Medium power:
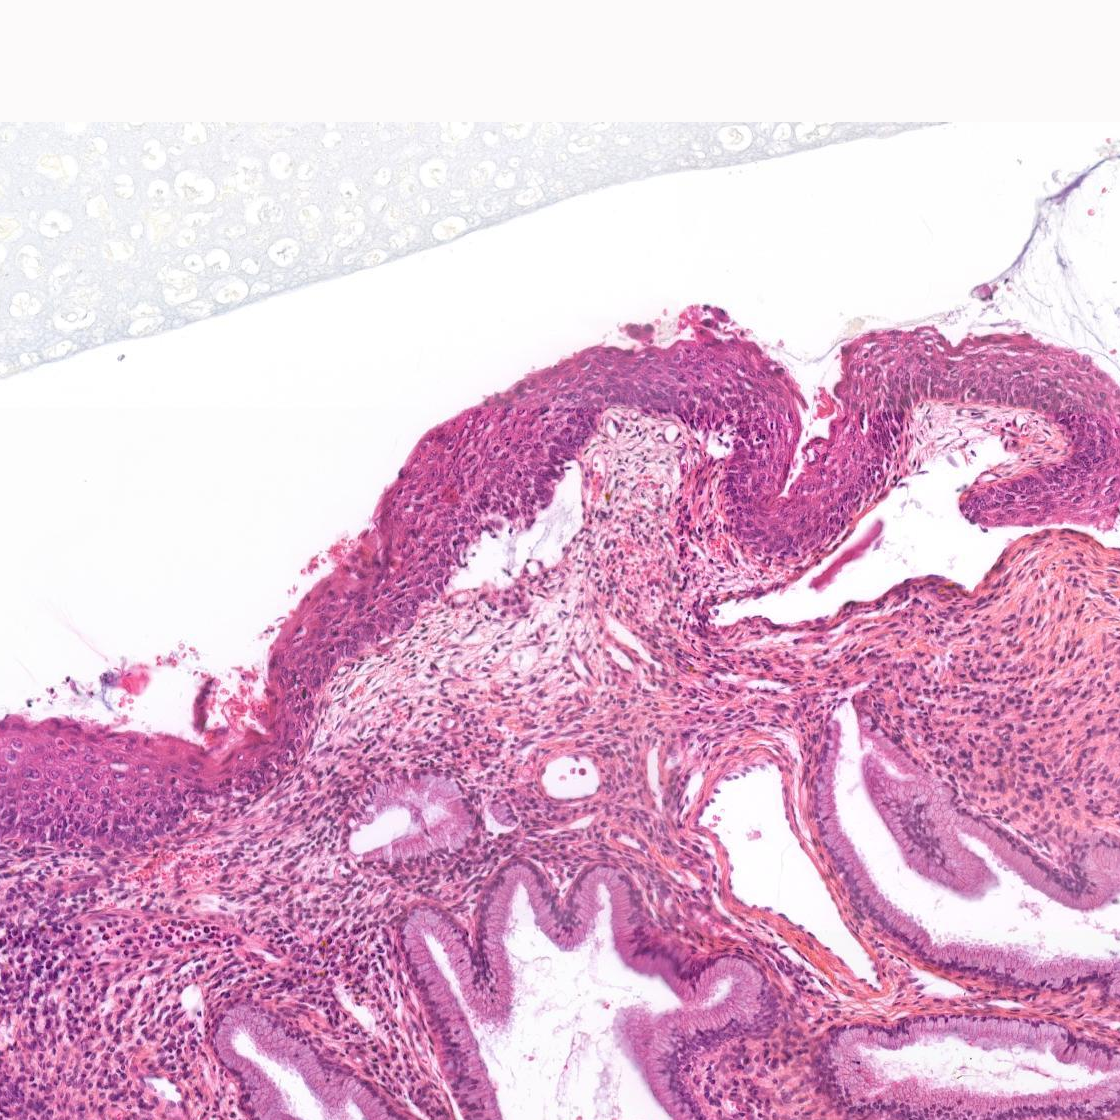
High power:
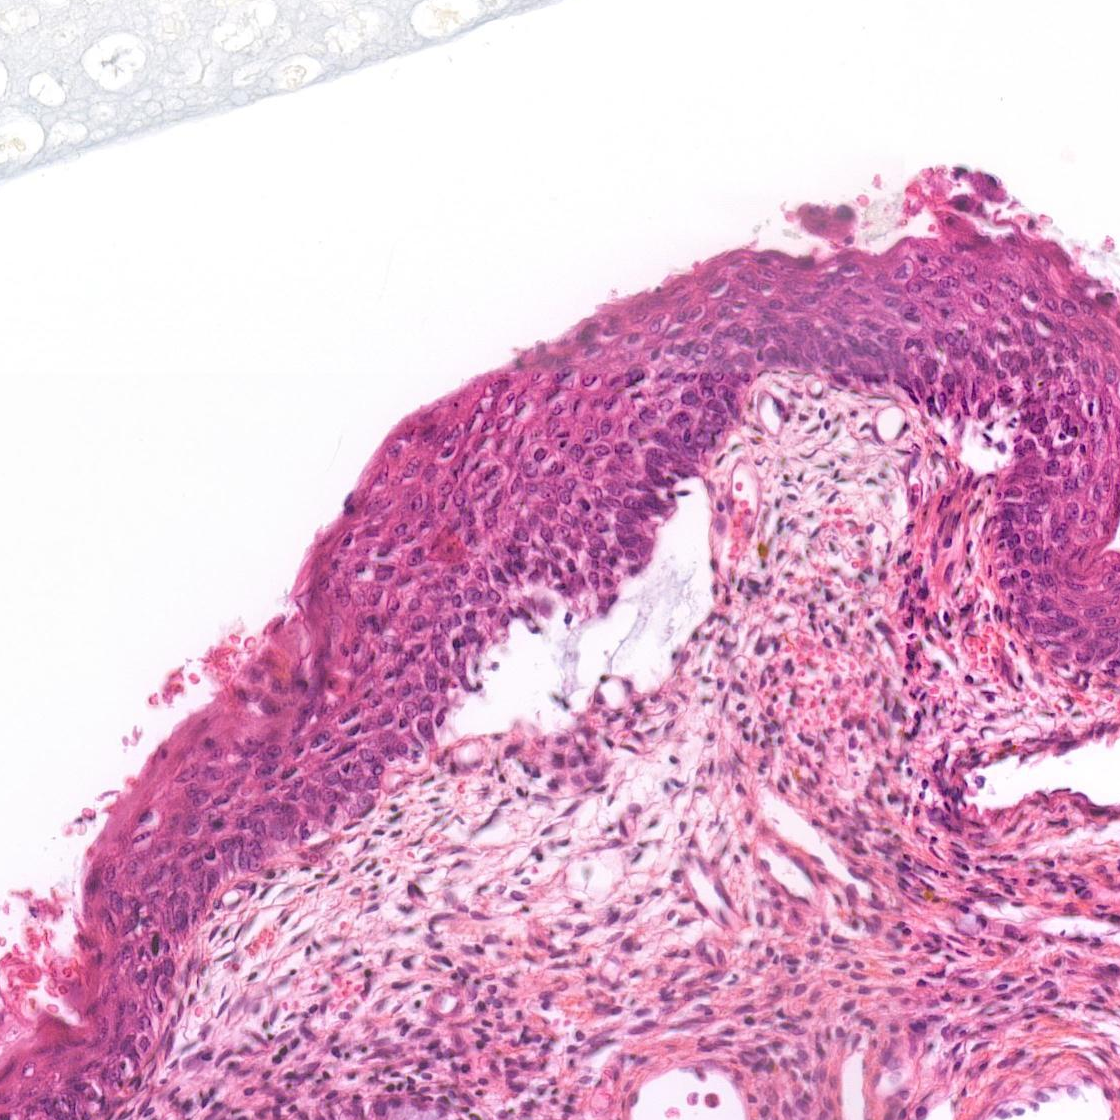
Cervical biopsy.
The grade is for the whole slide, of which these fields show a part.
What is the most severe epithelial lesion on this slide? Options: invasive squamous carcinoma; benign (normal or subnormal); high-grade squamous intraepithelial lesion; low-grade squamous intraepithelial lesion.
High-grade squamous intraepithelial lesion.